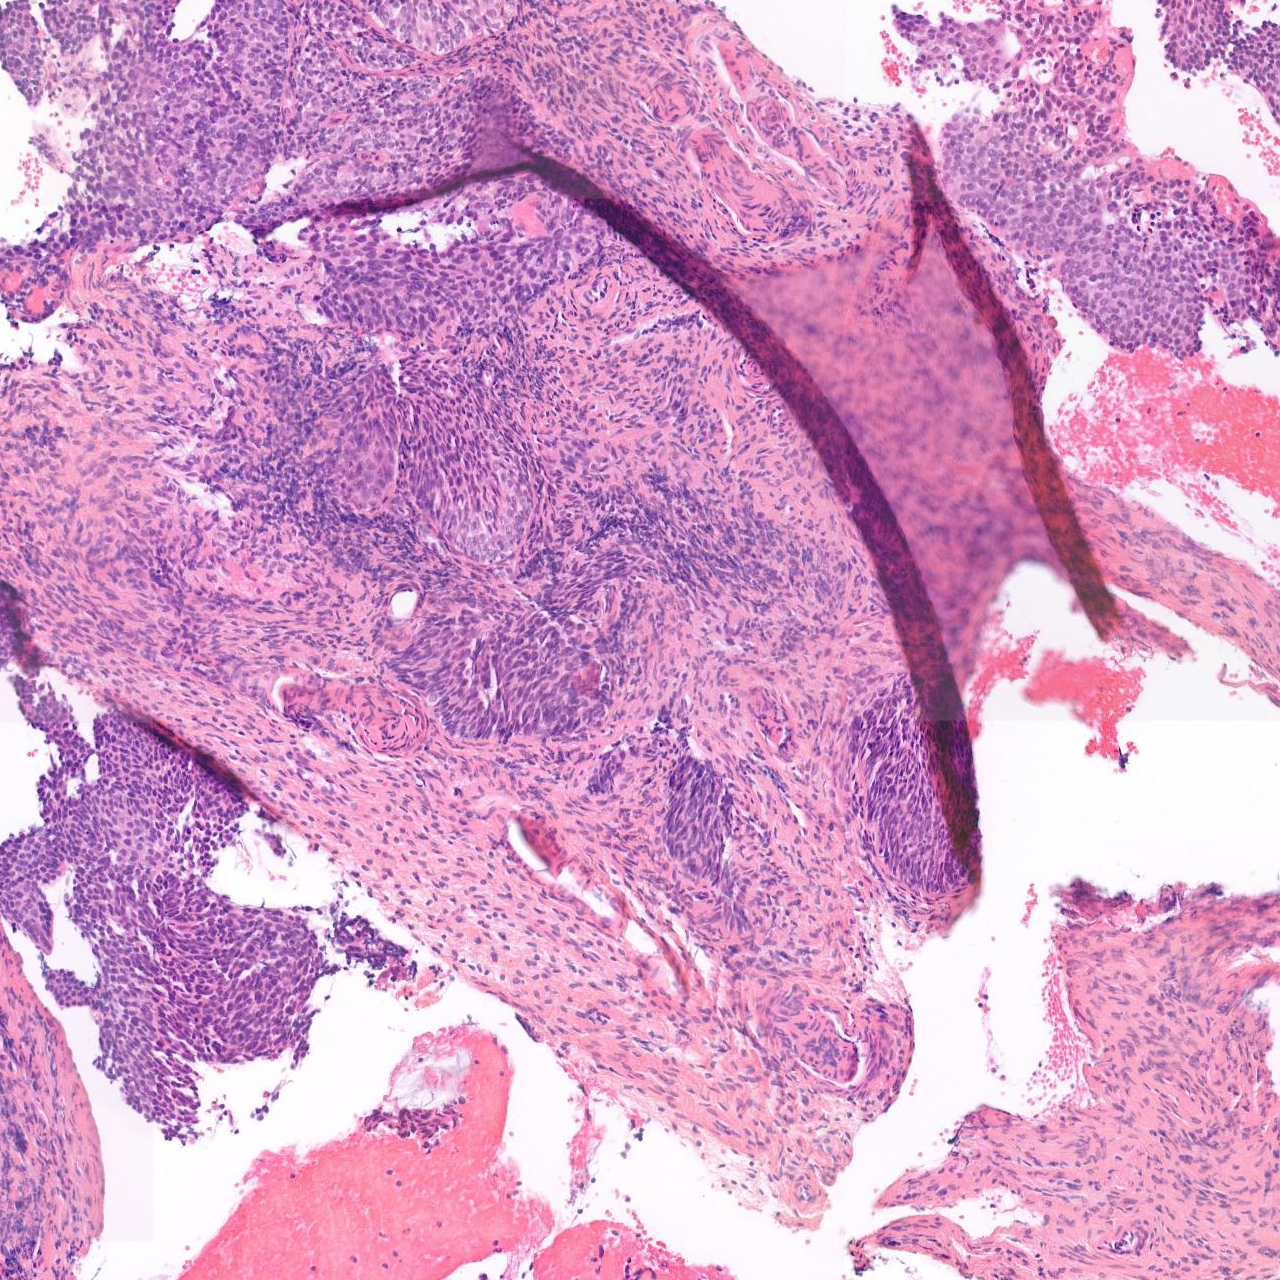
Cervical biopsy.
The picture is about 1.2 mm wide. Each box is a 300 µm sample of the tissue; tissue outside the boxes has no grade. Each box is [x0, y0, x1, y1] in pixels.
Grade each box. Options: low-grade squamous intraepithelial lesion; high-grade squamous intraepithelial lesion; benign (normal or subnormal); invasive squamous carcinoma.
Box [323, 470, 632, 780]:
Invasive squamous carcinoma.
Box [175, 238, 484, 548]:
Invasive squamous carcinoma.
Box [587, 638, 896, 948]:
Invasive squamous carcinoma.